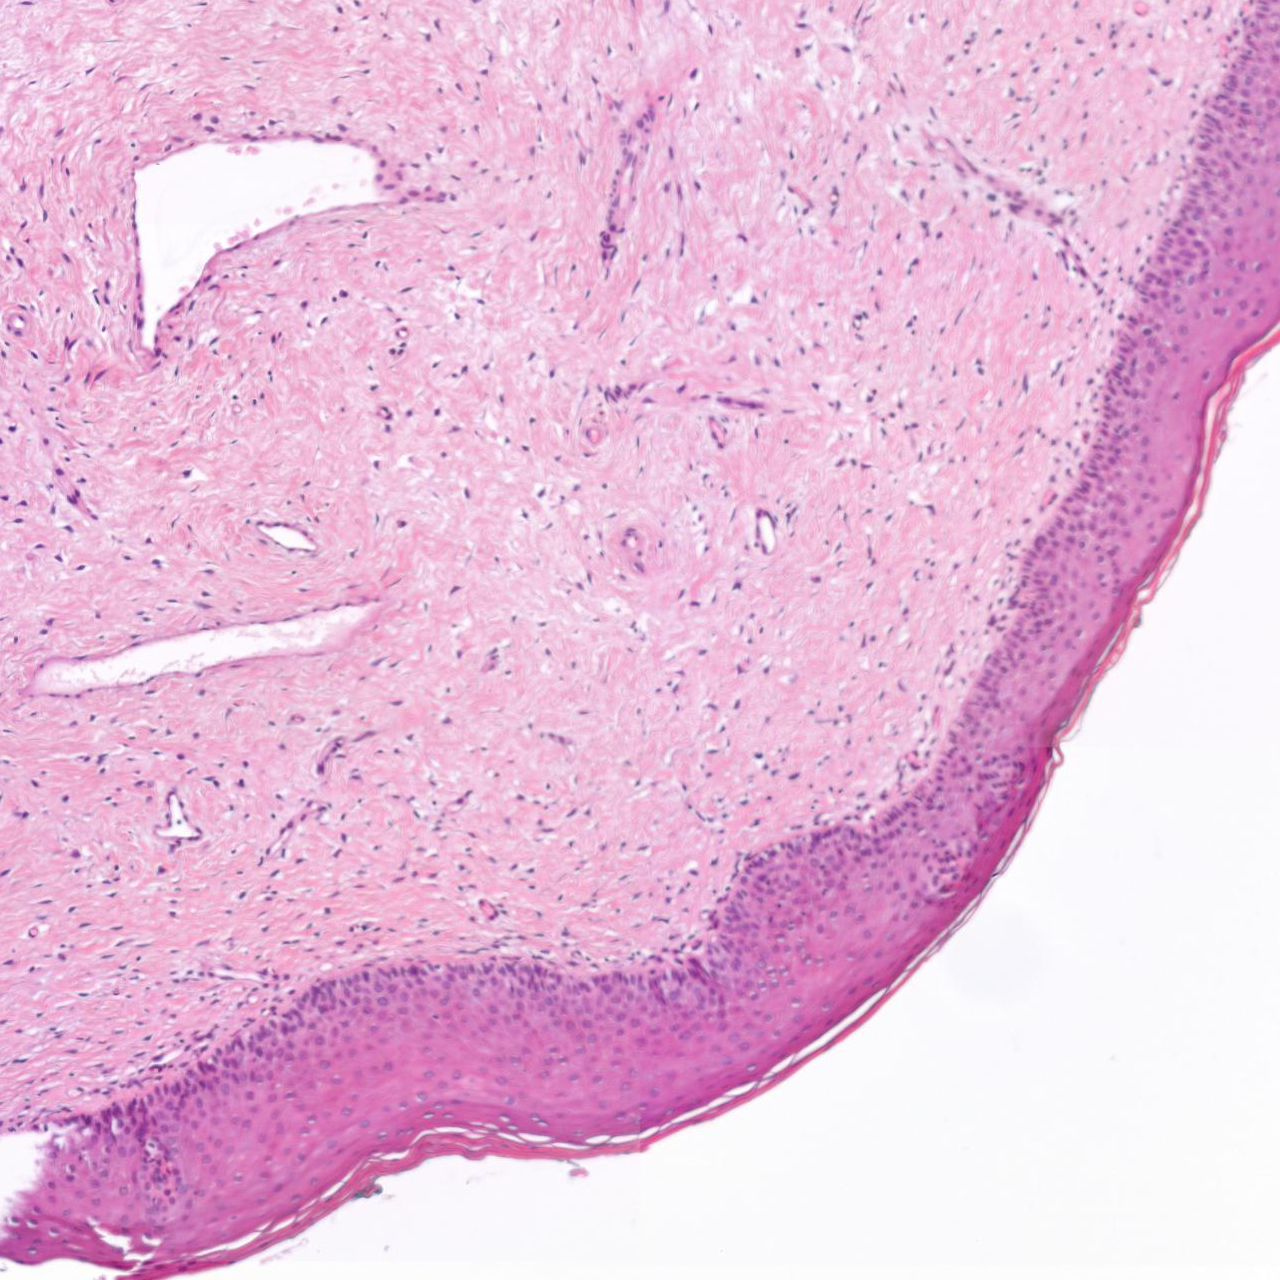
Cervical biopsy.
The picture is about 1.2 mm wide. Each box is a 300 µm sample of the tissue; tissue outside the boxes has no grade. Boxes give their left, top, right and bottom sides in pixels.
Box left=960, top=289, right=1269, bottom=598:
Benign.
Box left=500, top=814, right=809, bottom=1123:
Benign.